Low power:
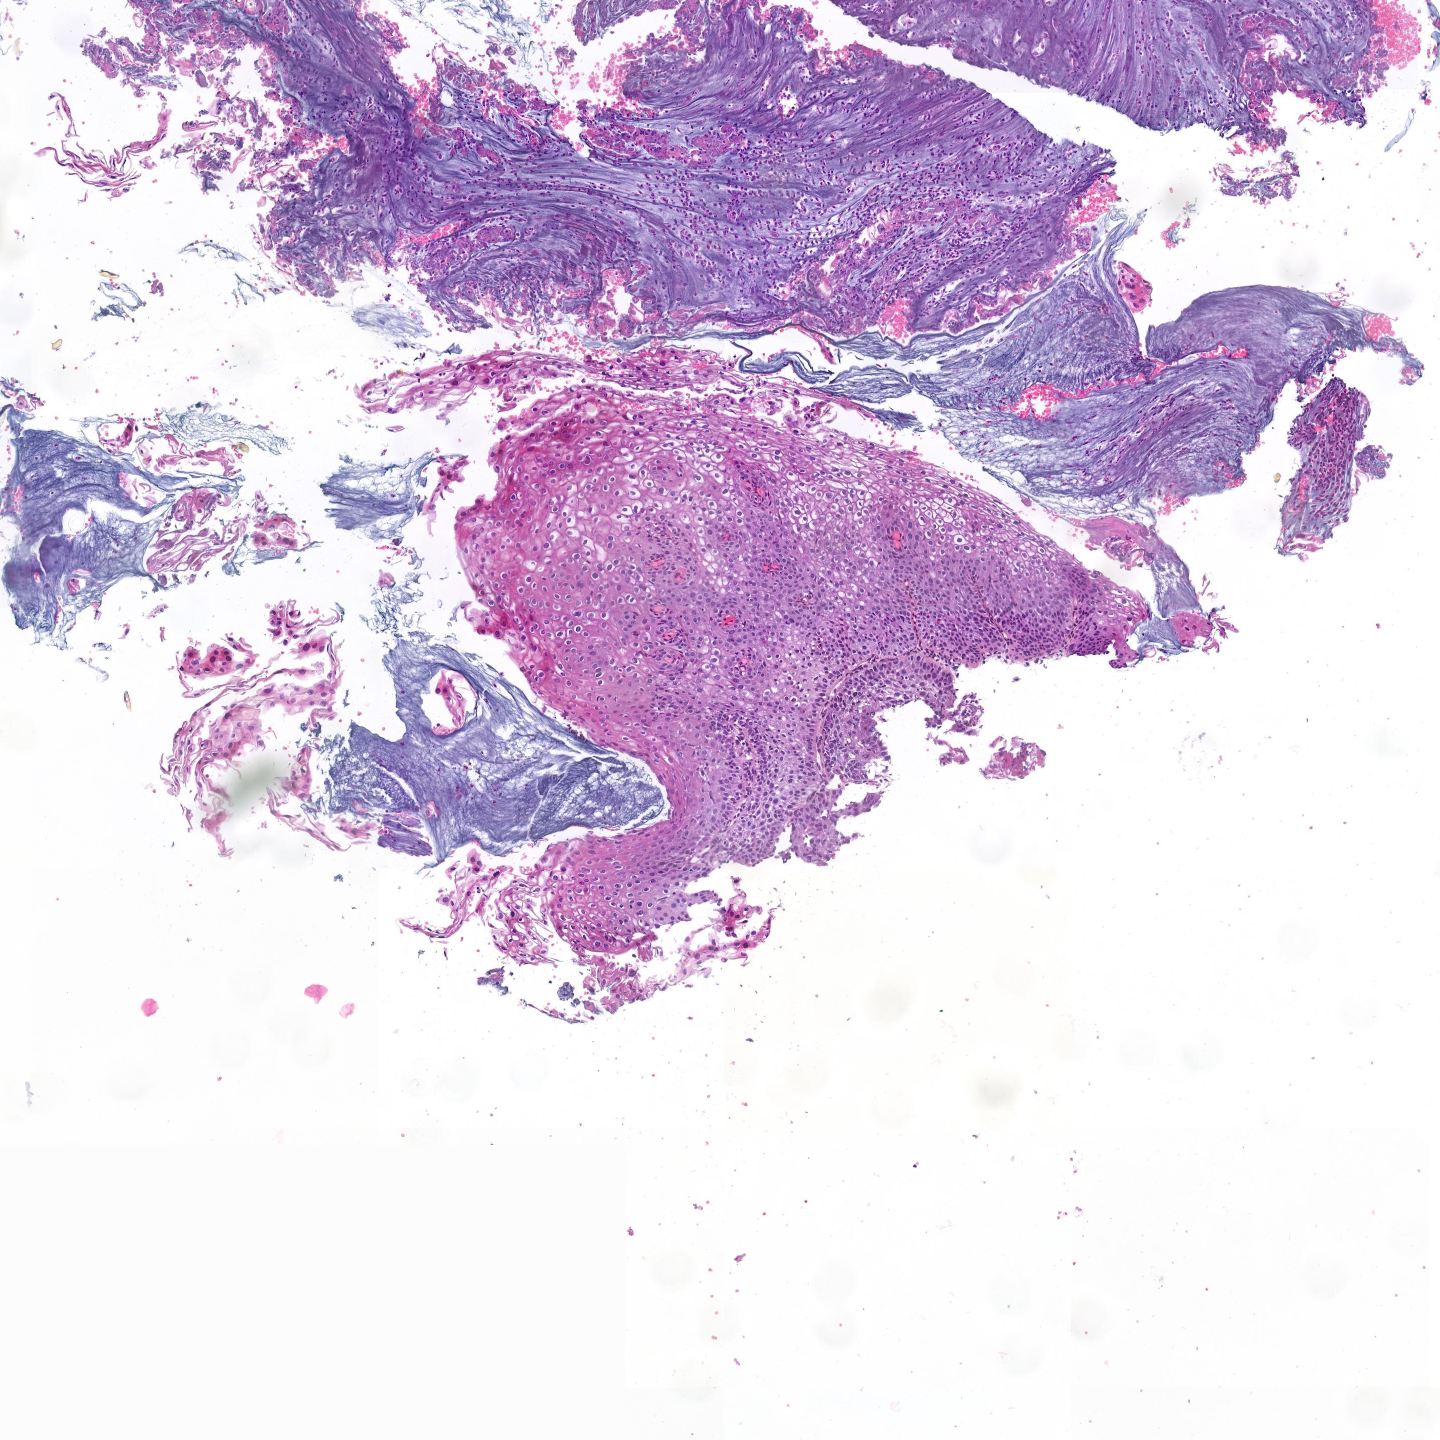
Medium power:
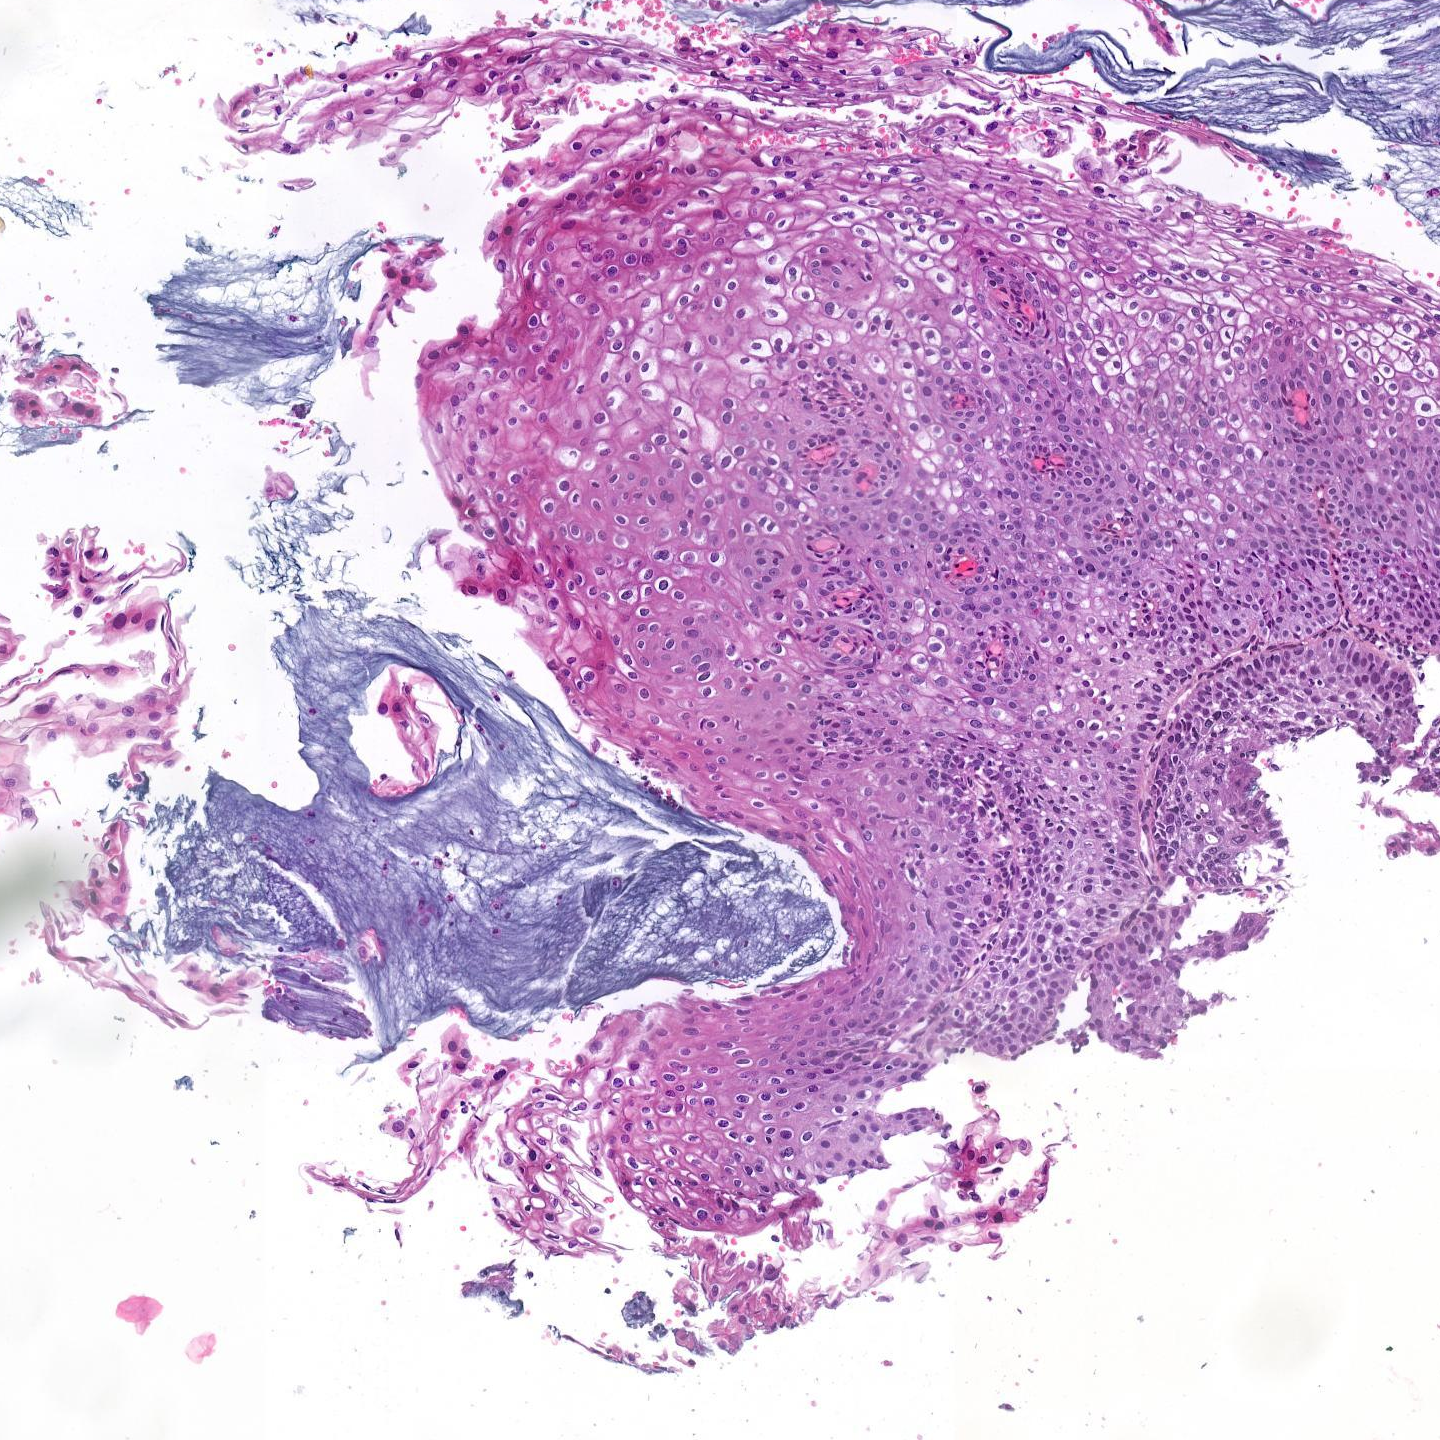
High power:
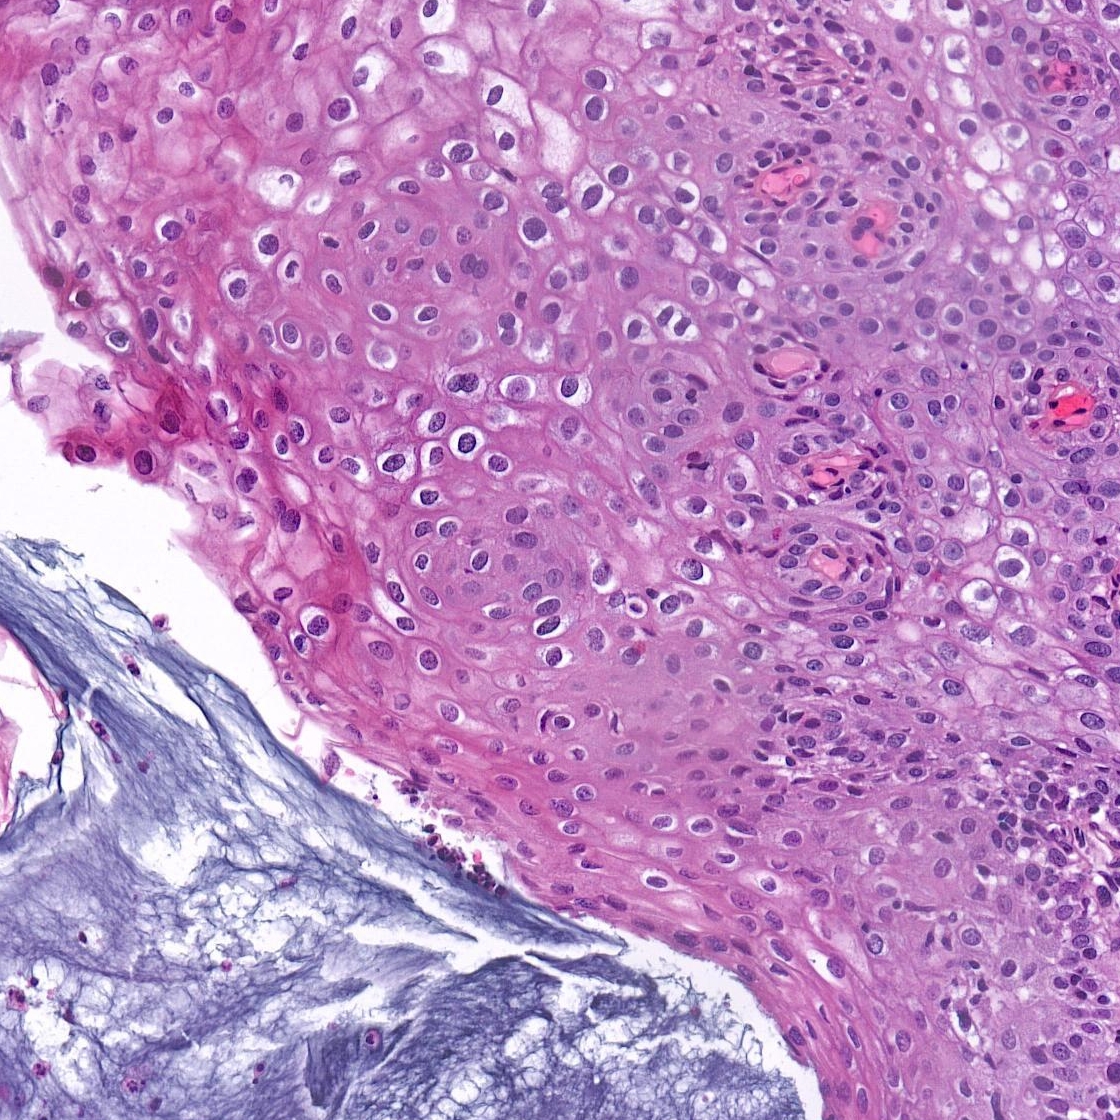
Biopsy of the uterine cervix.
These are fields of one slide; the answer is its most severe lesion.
Slide grade: low-grade squamous intraepithelial lesion.